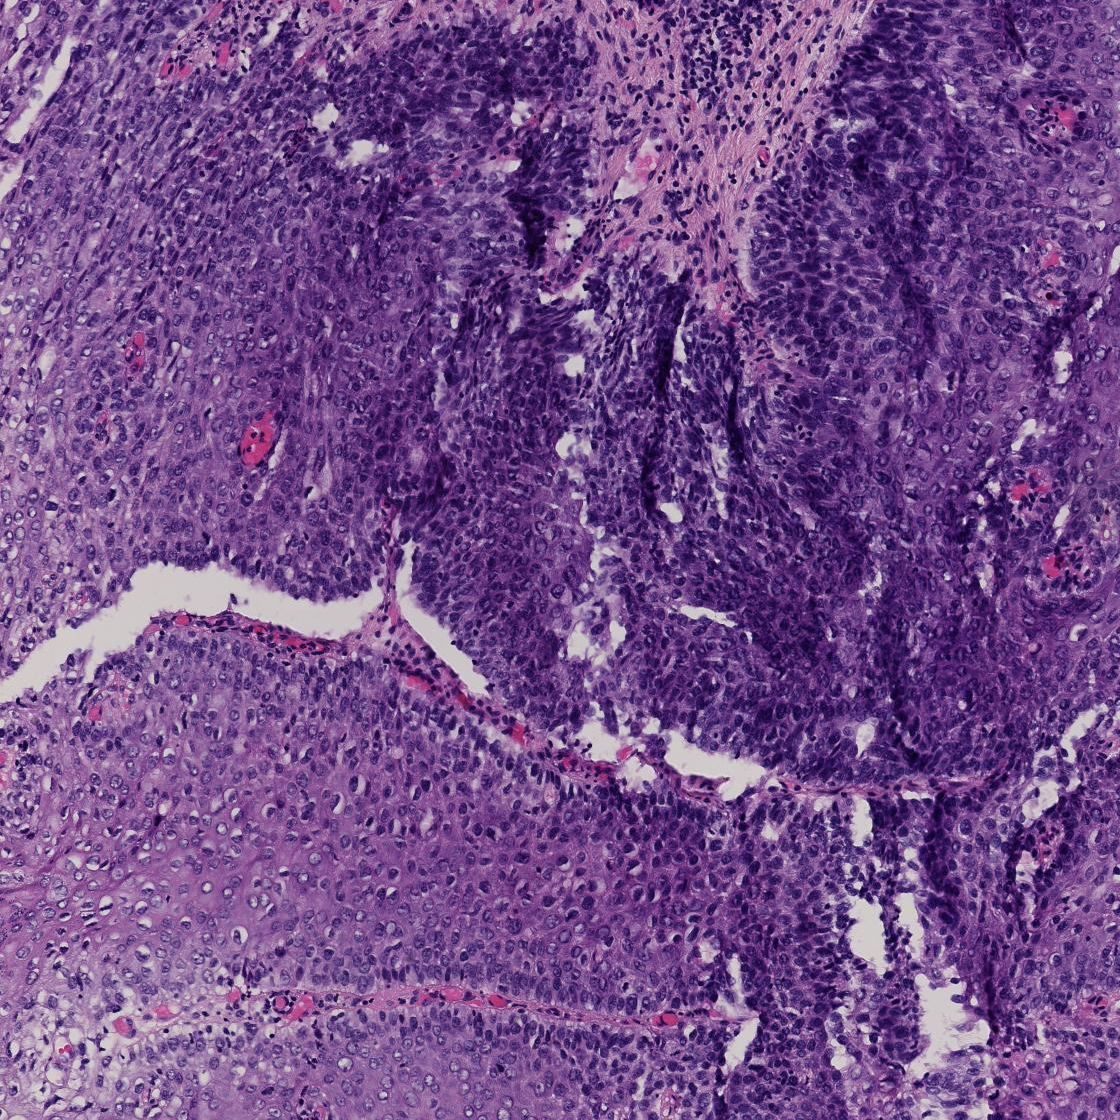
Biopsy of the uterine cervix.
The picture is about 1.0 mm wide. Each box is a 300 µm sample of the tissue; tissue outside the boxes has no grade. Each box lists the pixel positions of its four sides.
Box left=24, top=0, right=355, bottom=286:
High-grade squamous intraepithelial lesion.
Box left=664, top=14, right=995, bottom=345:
High-grade squamous intraepithelial lesion.
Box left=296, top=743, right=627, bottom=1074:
High-grade squamous intraepithelial lesion.